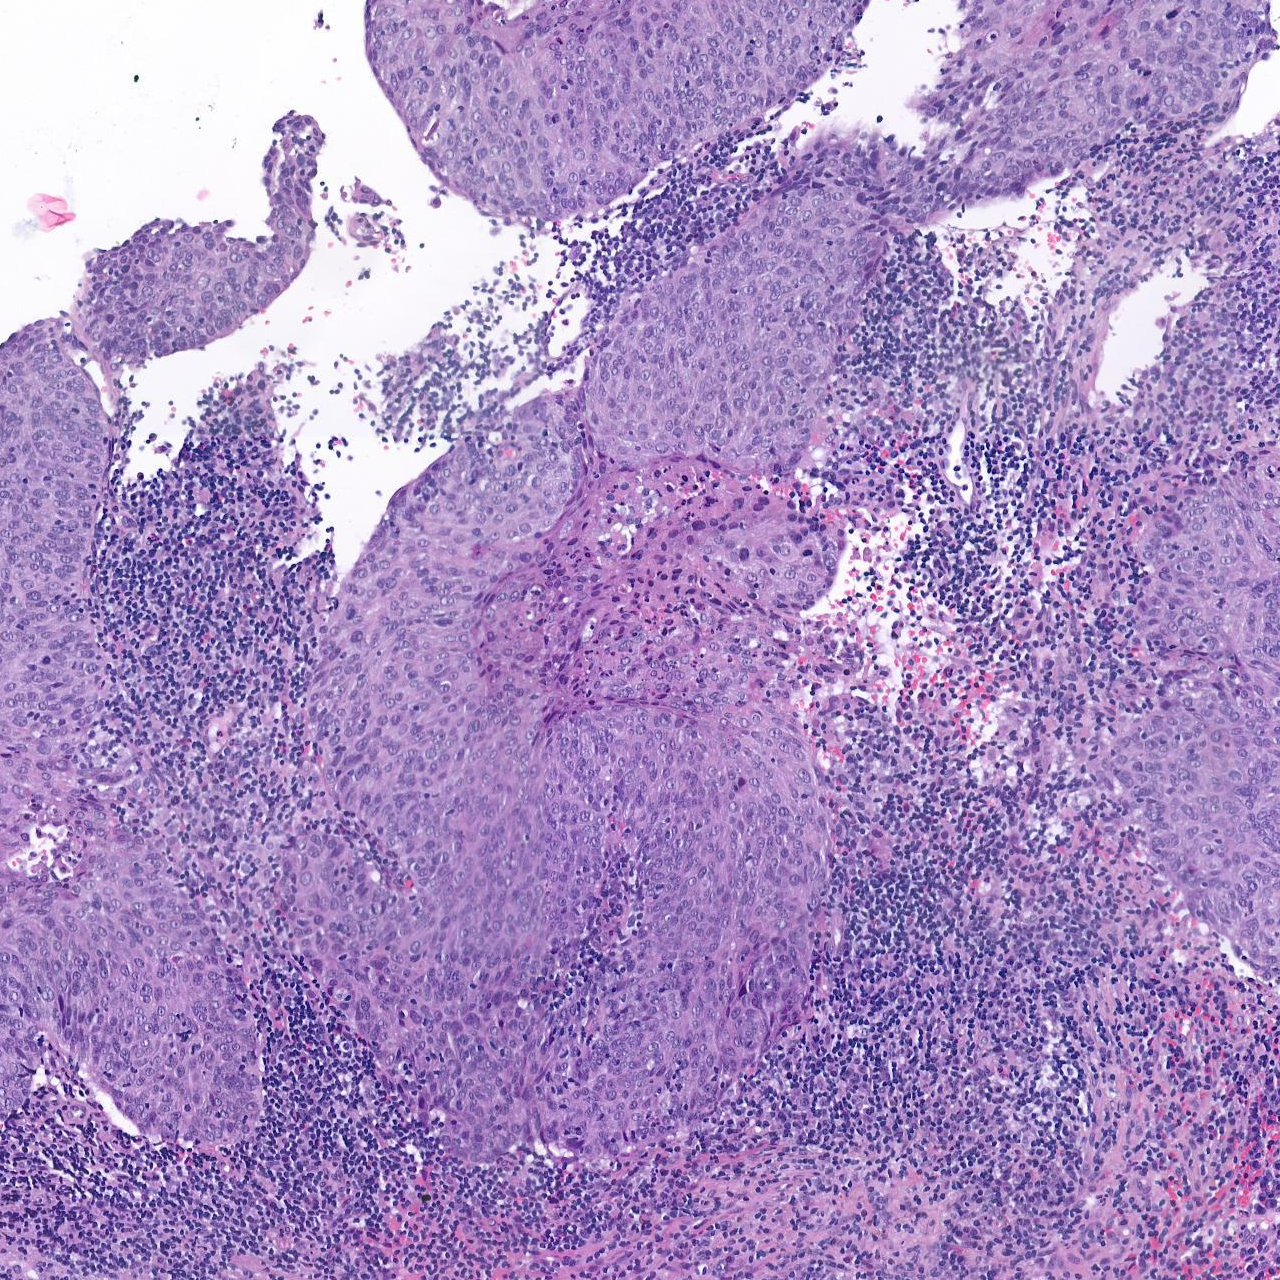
Biopsy of the uterine cervix.
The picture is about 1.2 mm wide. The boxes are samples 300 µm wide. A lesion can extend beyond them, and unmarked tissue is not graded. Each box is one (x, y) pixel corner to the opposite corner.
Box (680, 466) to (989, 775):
Invasive squamous carcinoma.